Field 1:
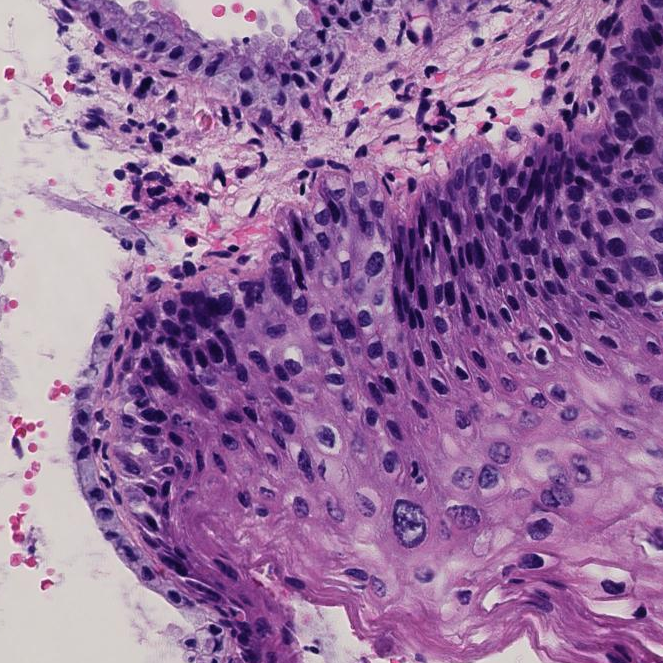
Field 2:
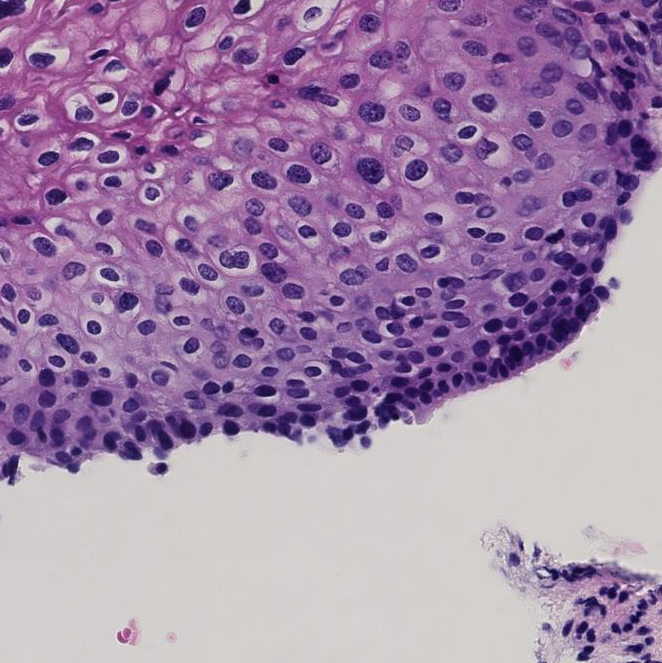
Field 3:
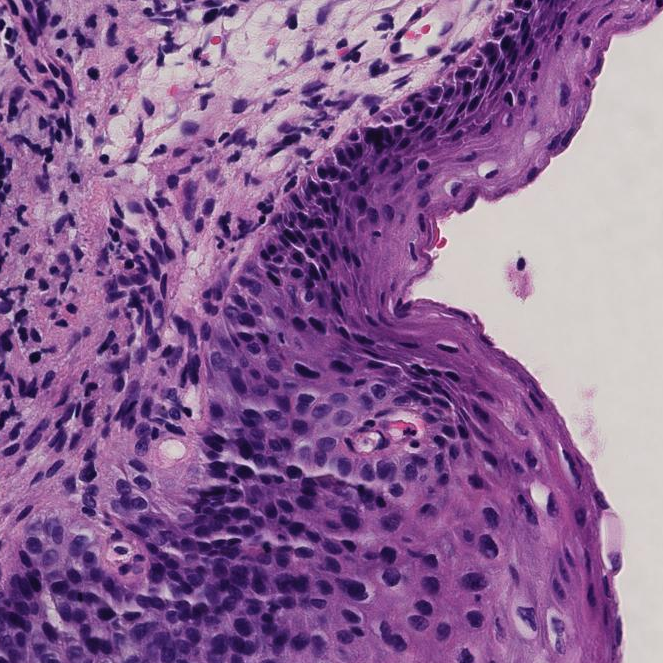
Cervical biopsy.
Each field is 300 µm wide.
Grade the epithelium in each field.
Field 1: LSIL (low-grade squamous intraepithelial lesion).
Field 2: LSIL (low-grade squamous intraepithelial lesion).
Field 3: LSIL (low-grade squamous intraepithelial lesion).